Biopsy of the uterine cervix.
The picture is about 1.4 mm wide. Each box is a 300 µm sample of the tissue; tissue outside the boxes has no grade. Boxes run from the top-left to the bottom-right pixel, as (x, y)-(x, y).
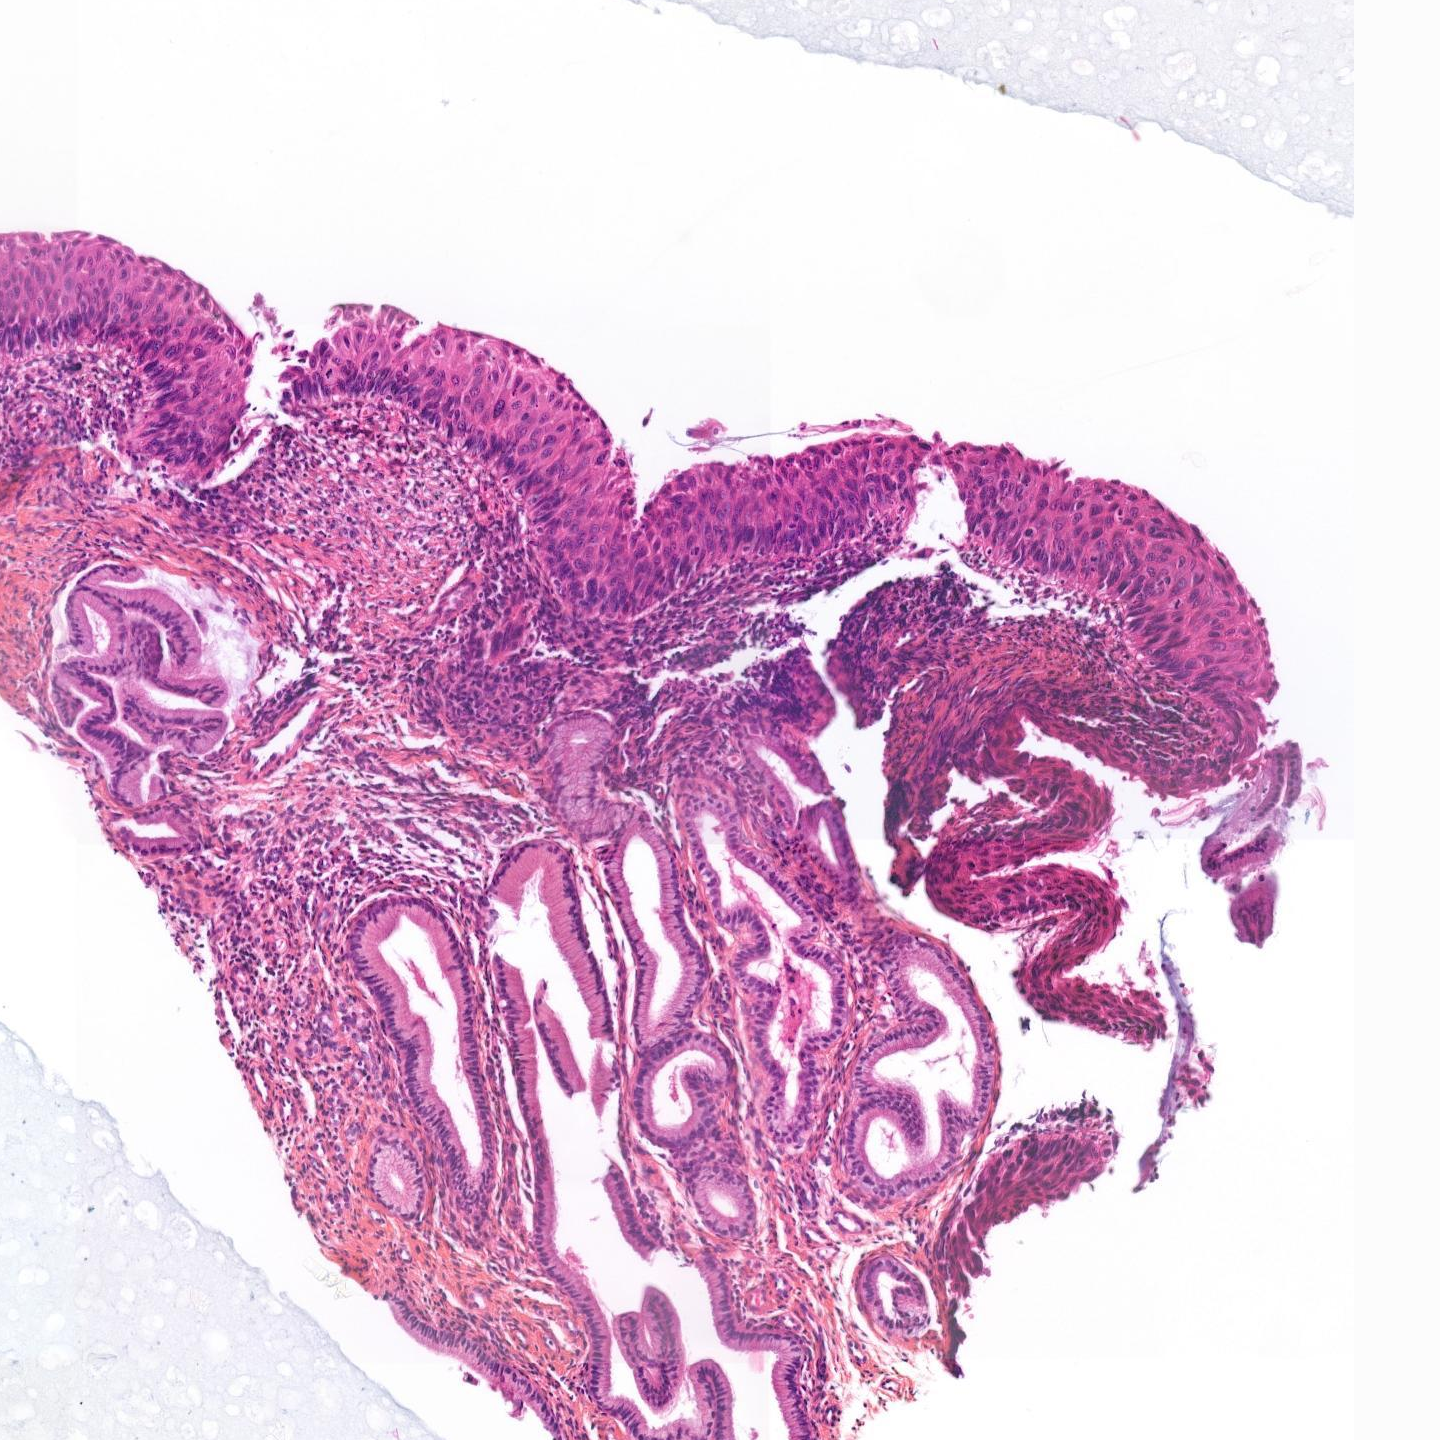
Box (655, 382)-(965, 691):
HSIL (high-grade squamous intraepithelial lesion).
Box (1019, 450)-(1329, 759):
HSIL (high-grade squamous intraepithelial lesion).
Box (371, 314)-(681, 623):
HSIL (high-grade squamous intraepithelial lesion).
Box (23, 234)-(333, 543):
HSIL (high-grade squamous intraepithelial lesion).